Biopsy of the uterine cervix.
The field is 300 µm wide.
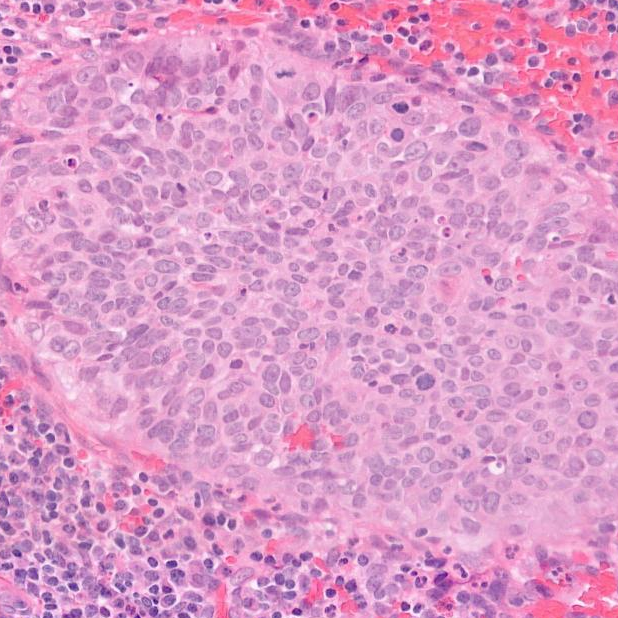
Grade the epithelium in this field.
Invasive cancer (squamous carcinoma).